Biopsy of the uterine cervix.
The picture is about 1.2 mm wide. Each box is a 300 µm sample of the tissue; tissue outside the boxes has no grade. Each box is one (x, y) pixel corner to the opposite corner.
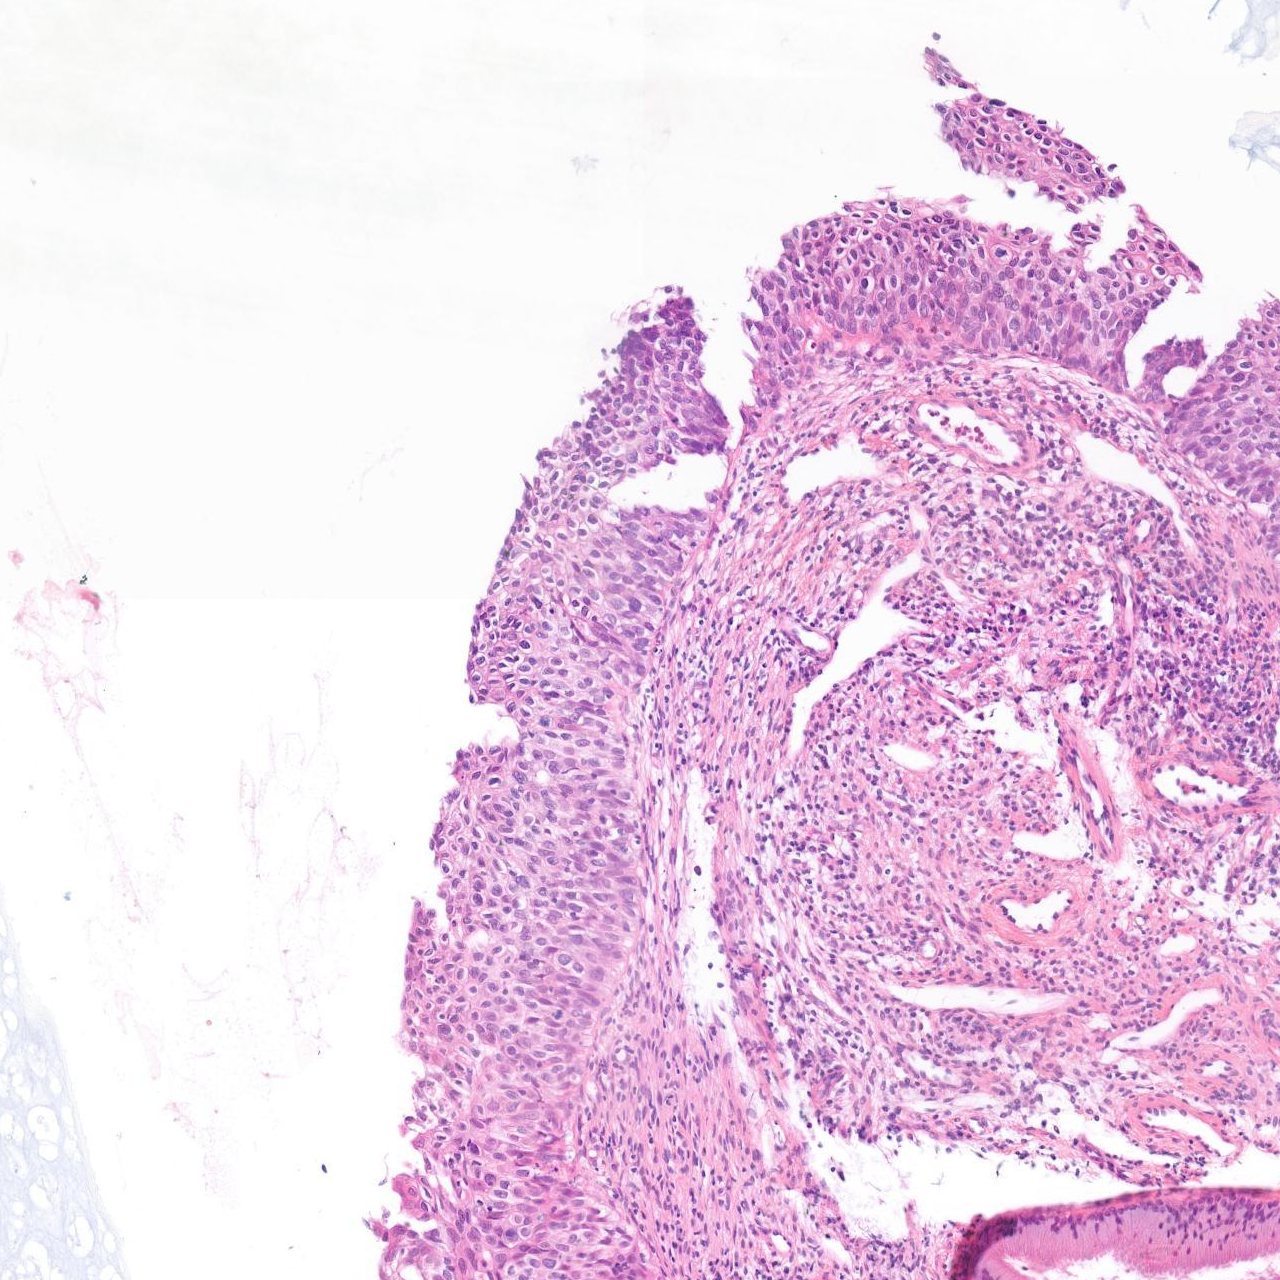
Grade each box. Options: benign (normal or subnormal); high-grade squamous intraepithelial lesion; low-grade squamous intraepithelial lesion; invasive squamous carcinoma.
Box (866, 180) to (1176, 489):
High-grade squamous intraepithelial lesion.
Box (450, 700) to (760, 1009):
High-grade squamous intraepithelial lesion.